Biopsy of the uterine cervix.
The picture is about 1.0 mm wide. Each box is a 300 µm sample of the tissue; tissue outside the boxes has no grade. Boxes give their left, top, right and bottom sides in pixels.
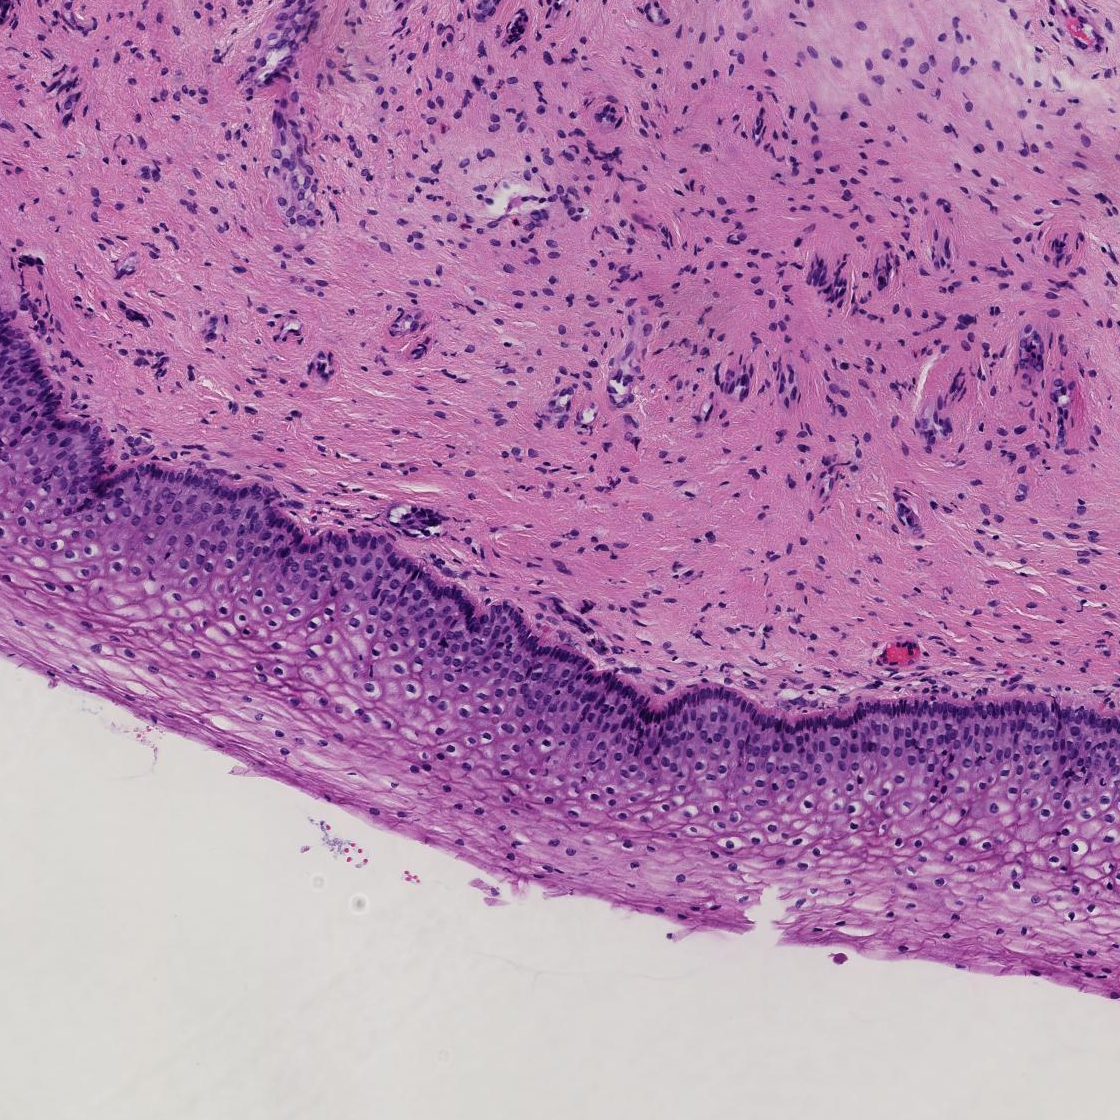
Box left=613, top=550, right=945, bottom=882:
Benign (normal or subnormal).
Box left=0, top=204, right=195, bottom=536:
Benign (normal or subnormal).